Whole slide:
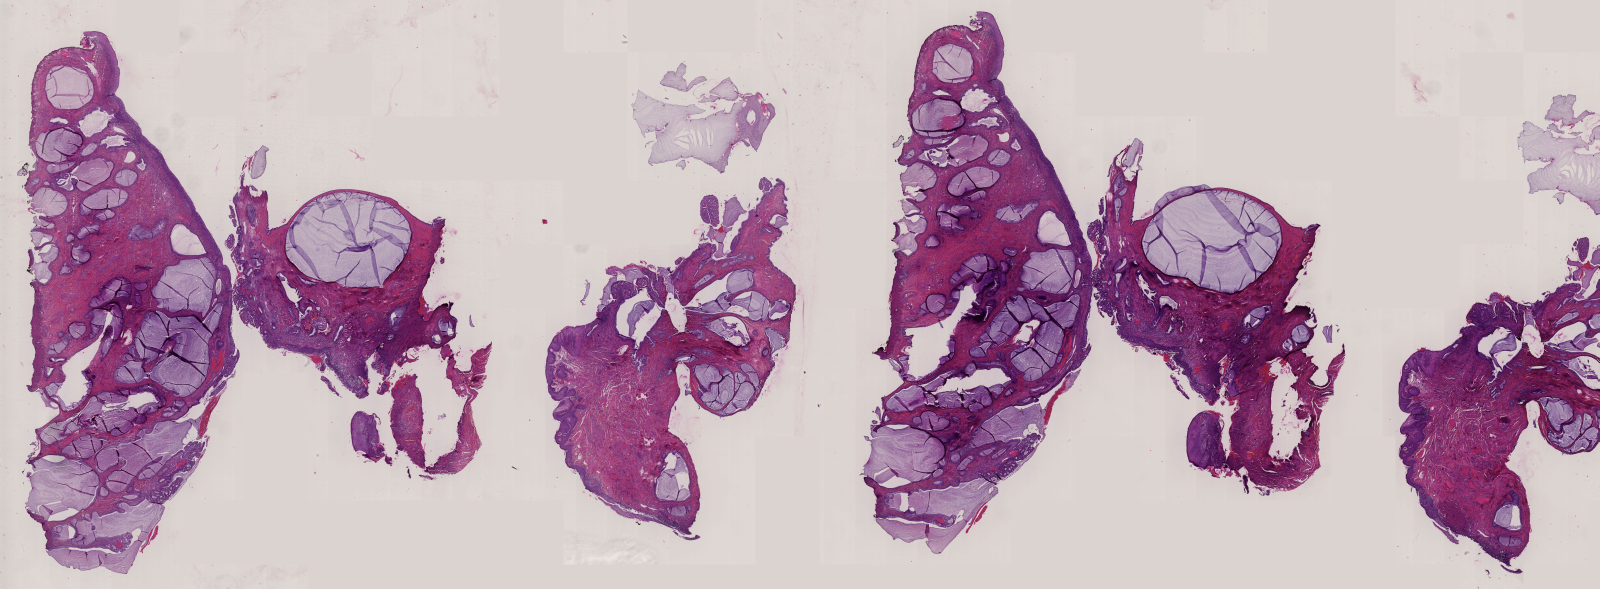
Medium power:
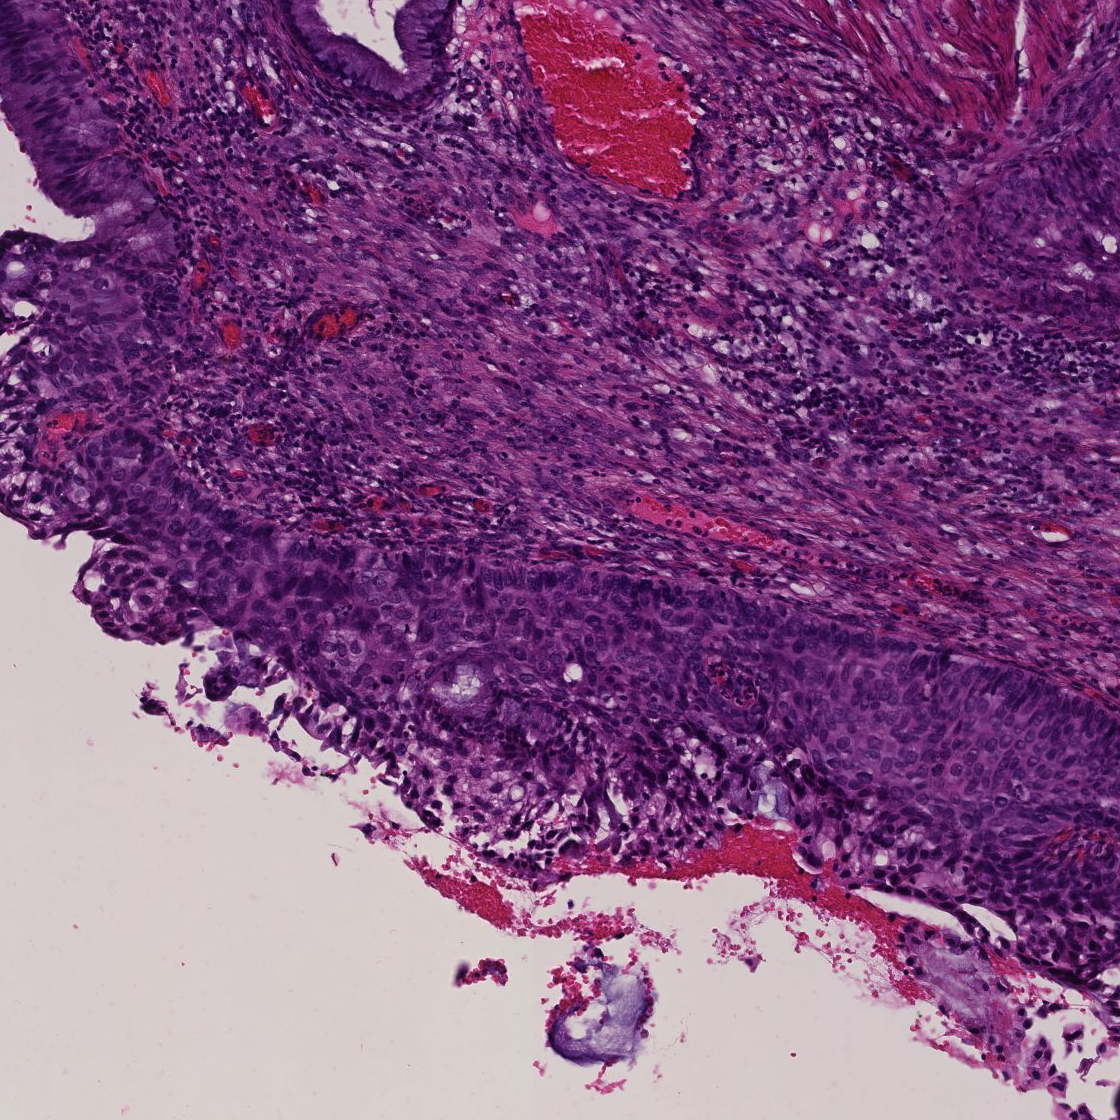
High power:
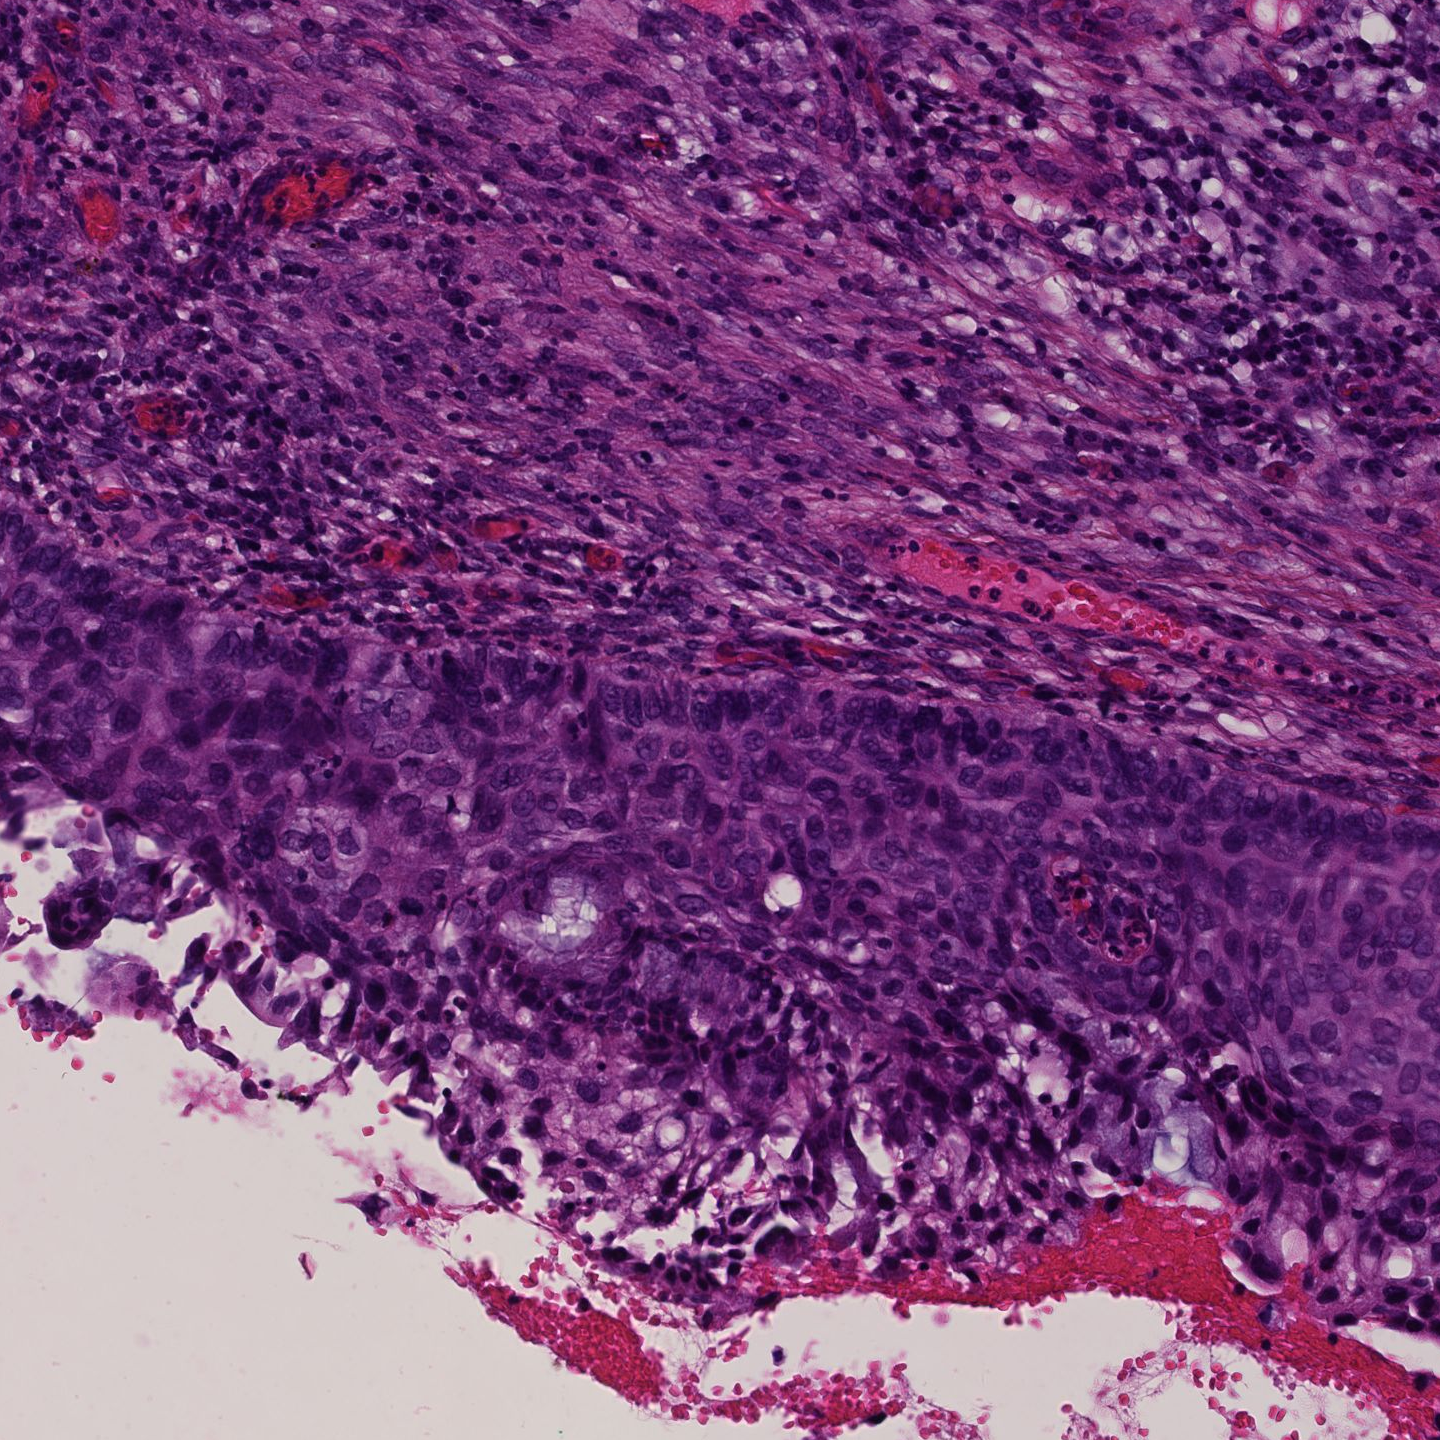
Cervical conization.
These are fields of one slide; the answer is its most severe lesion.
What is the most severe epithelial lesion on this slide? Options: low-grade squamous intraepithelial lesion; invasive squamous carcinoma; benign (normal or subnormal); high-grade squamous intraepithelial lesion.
High-grade squamous intraepithelial lesion.